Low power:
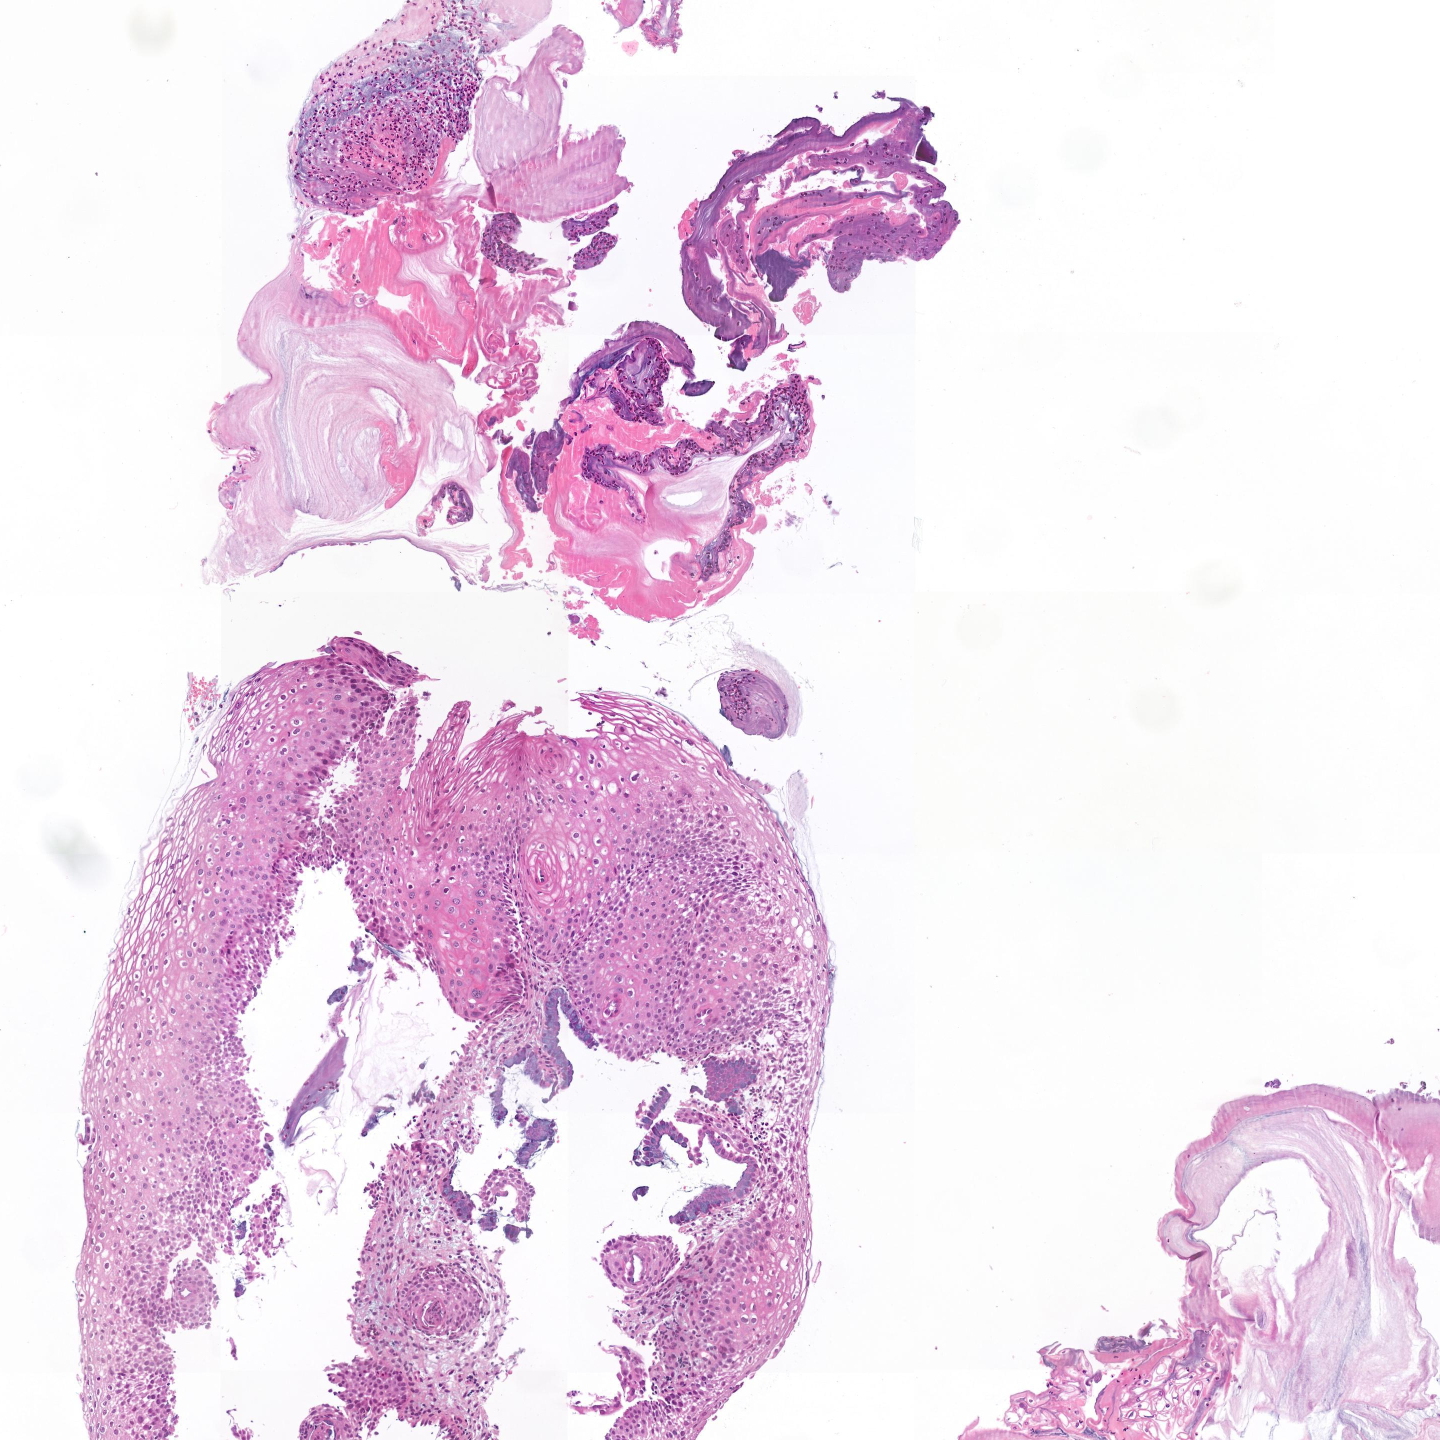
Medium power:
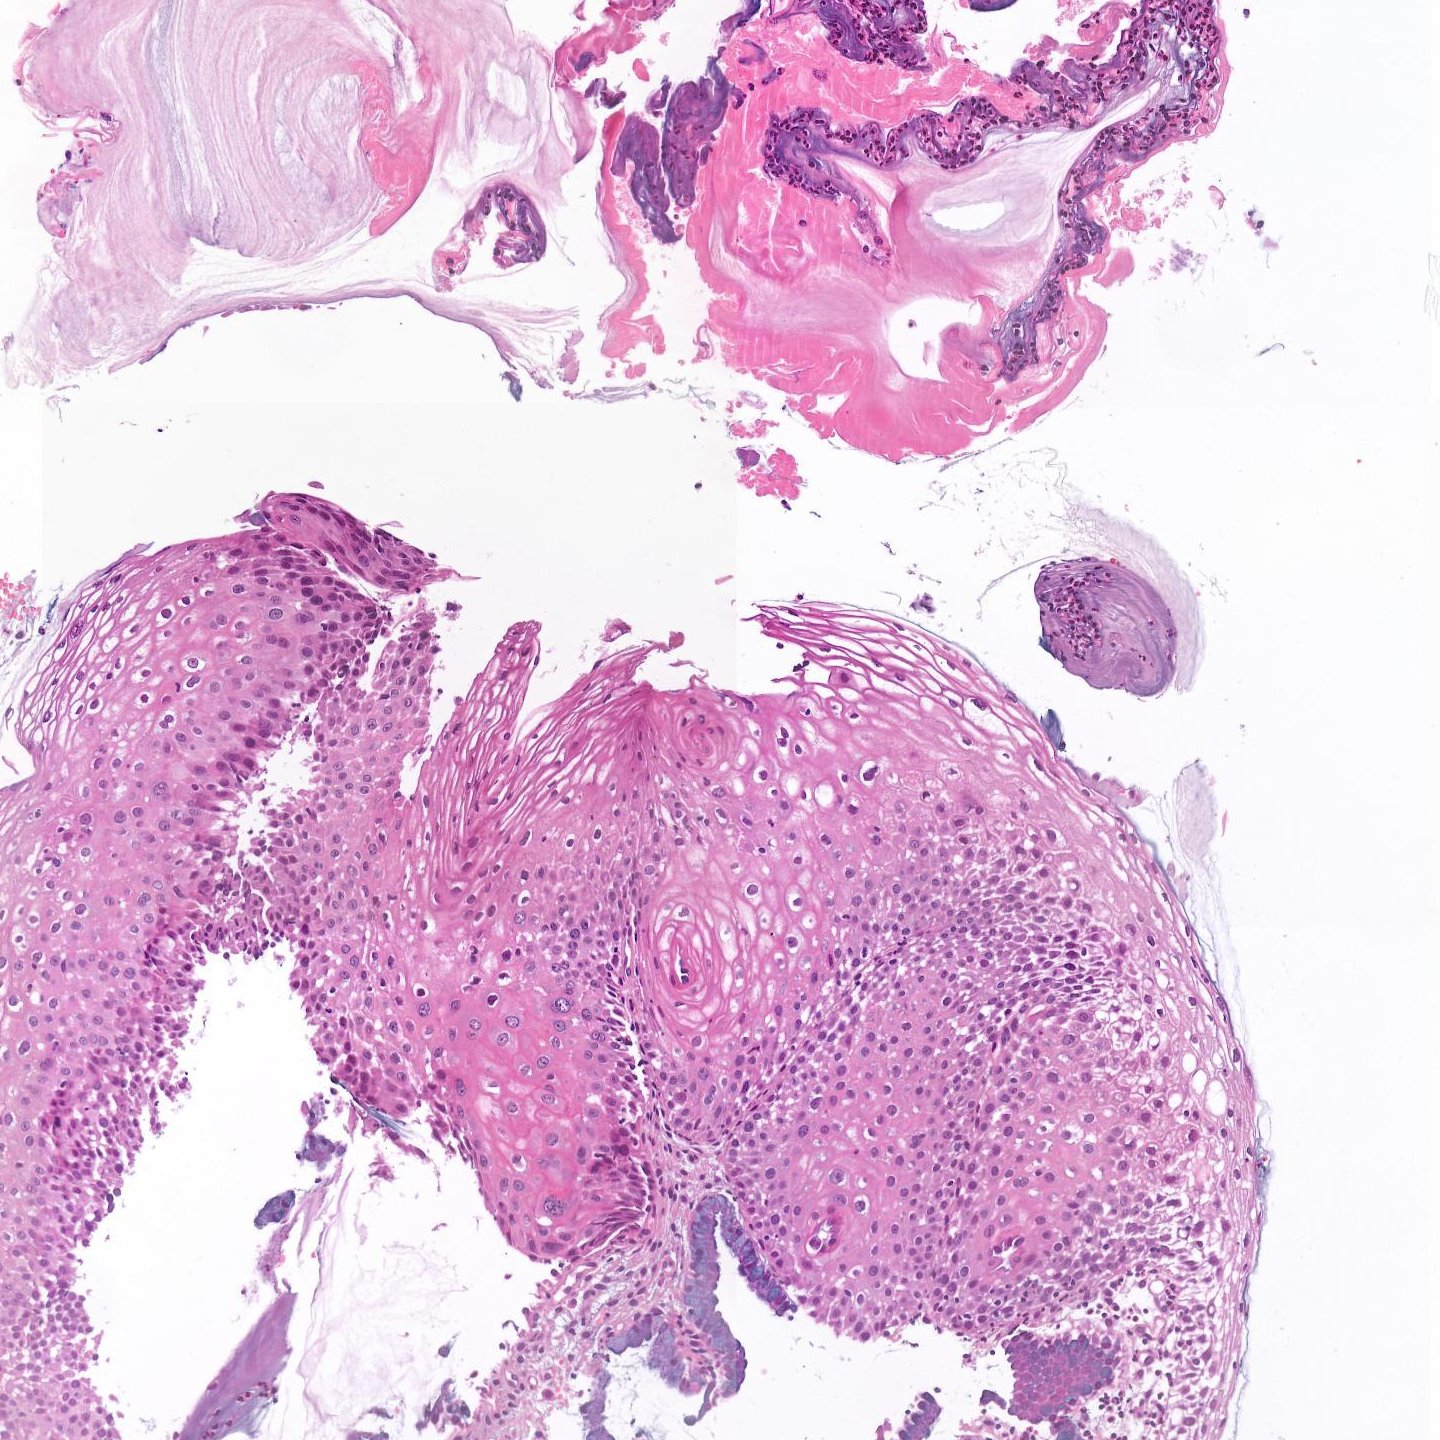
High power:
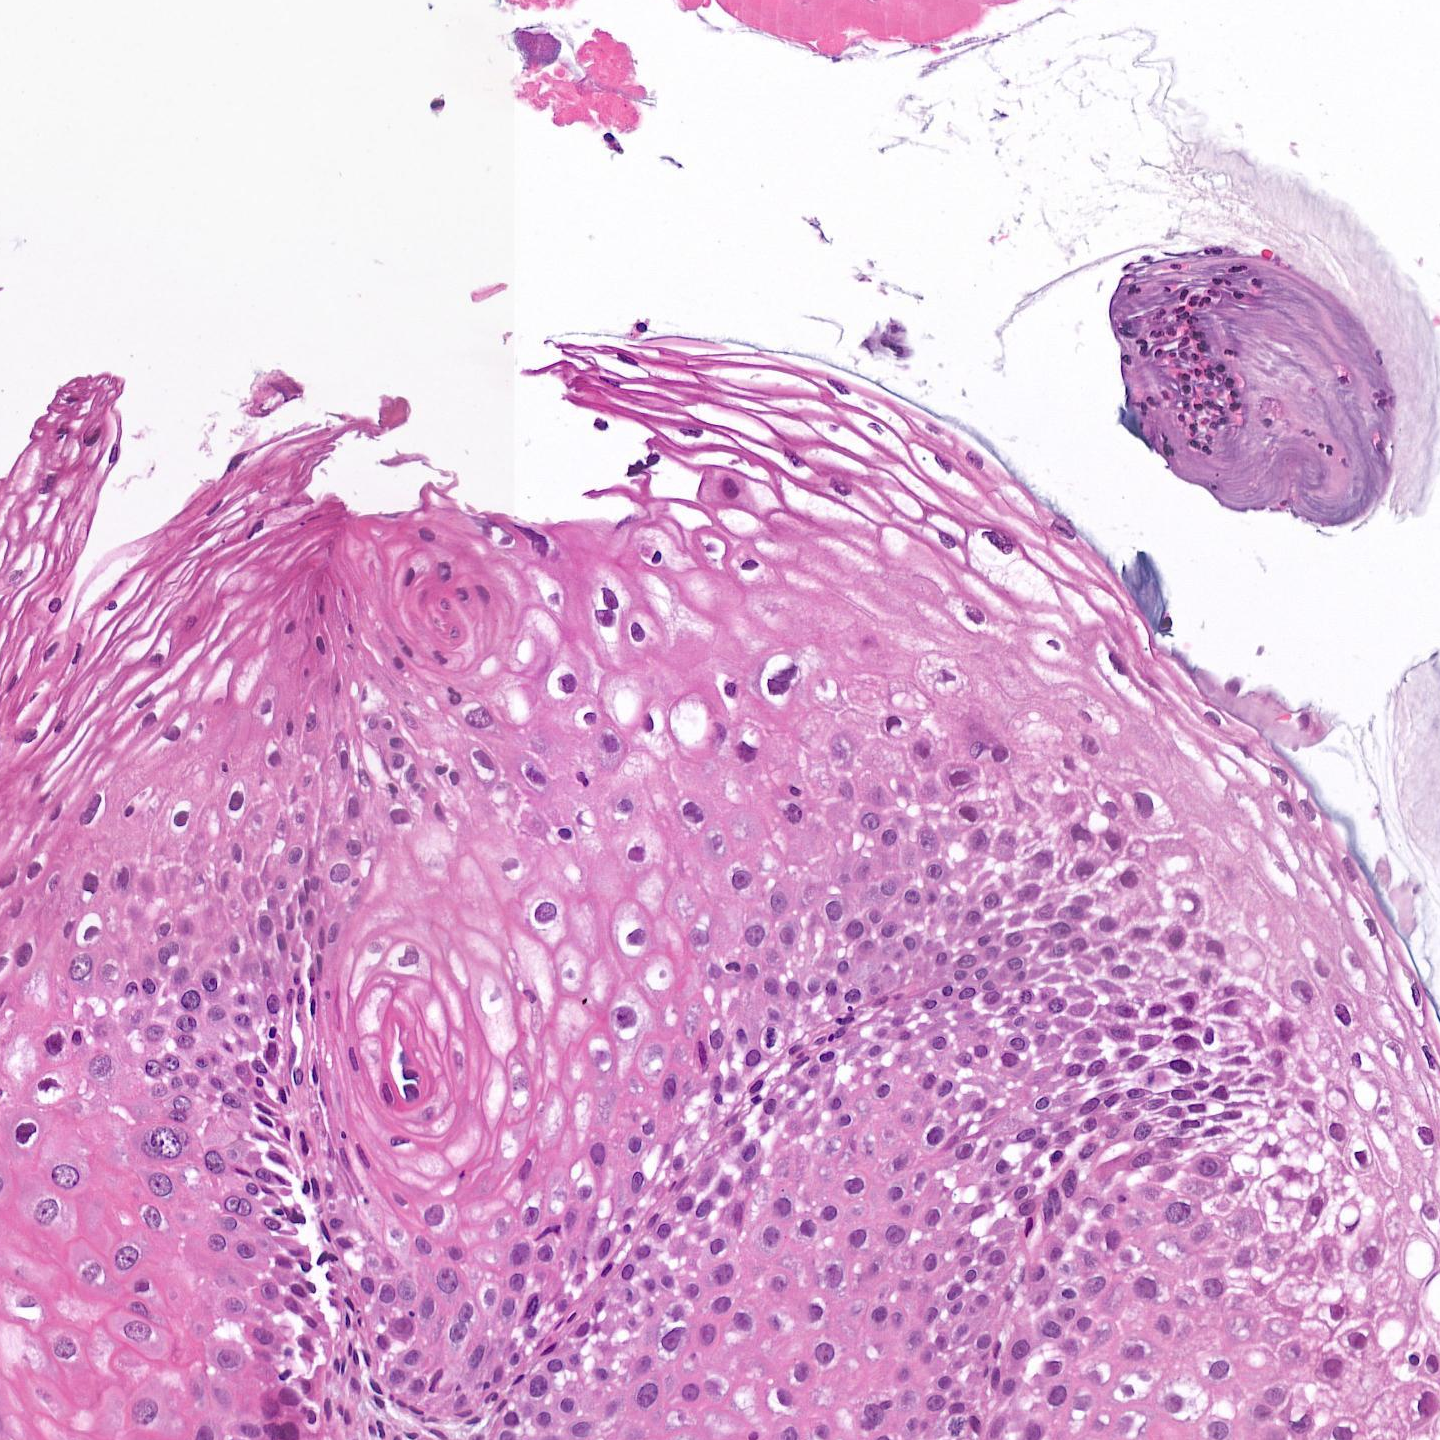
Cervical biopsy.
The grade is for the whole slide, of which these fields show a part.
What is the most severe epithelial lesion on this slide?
Slide grade: low-grade squamous intraepithelial lesion.